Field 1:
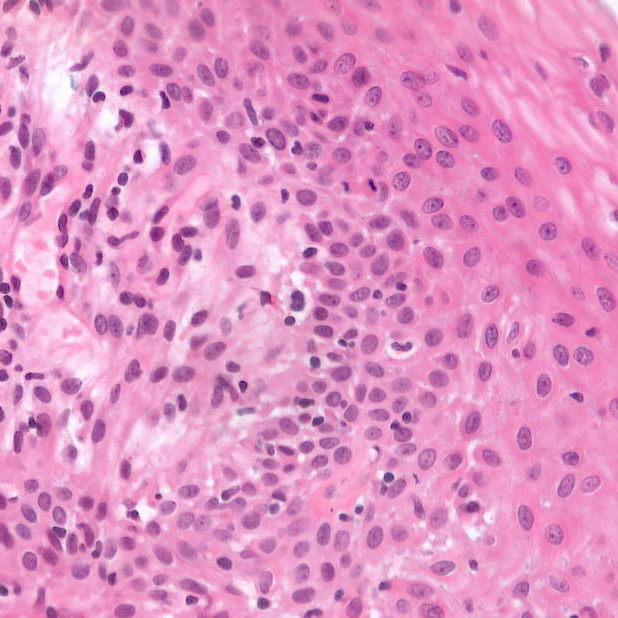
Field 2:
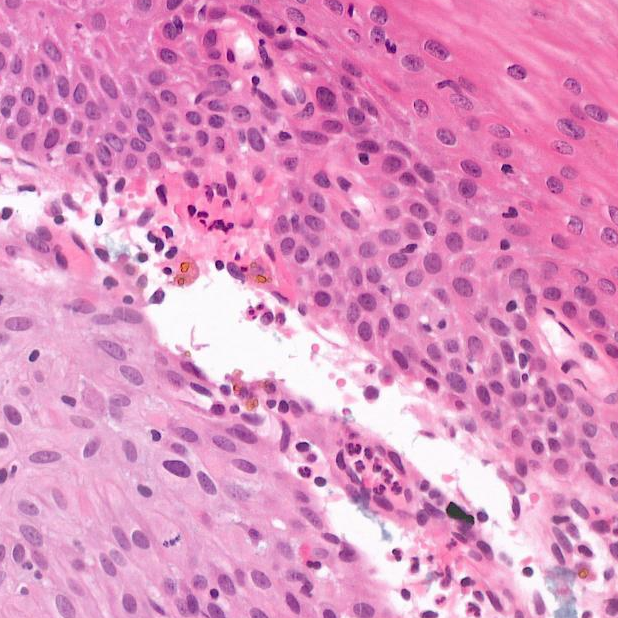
Biopsy of the uterine cervix.
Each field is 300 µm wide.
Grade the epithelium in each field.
Field 1: benign.
Field 2: benign.